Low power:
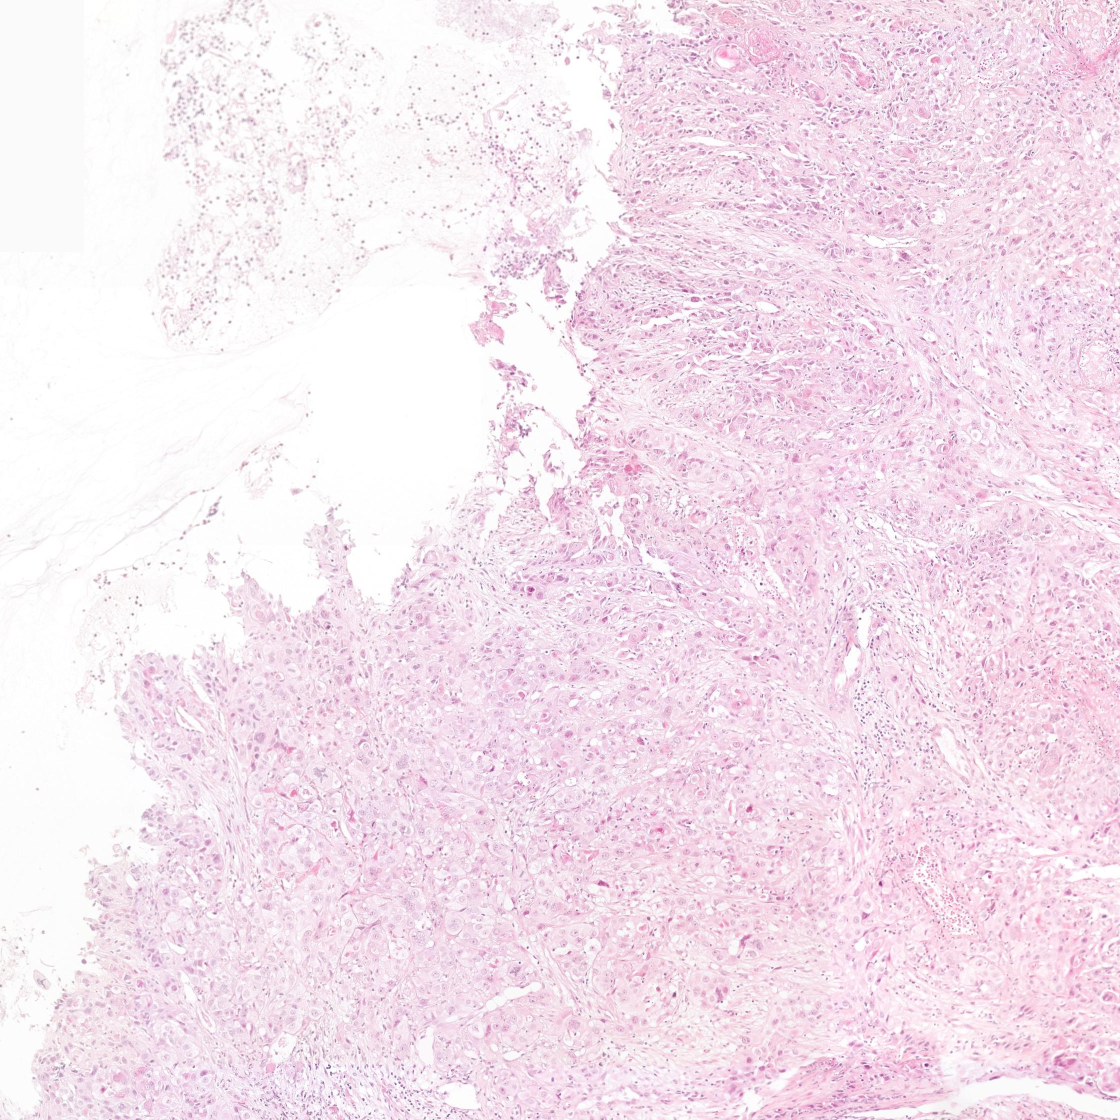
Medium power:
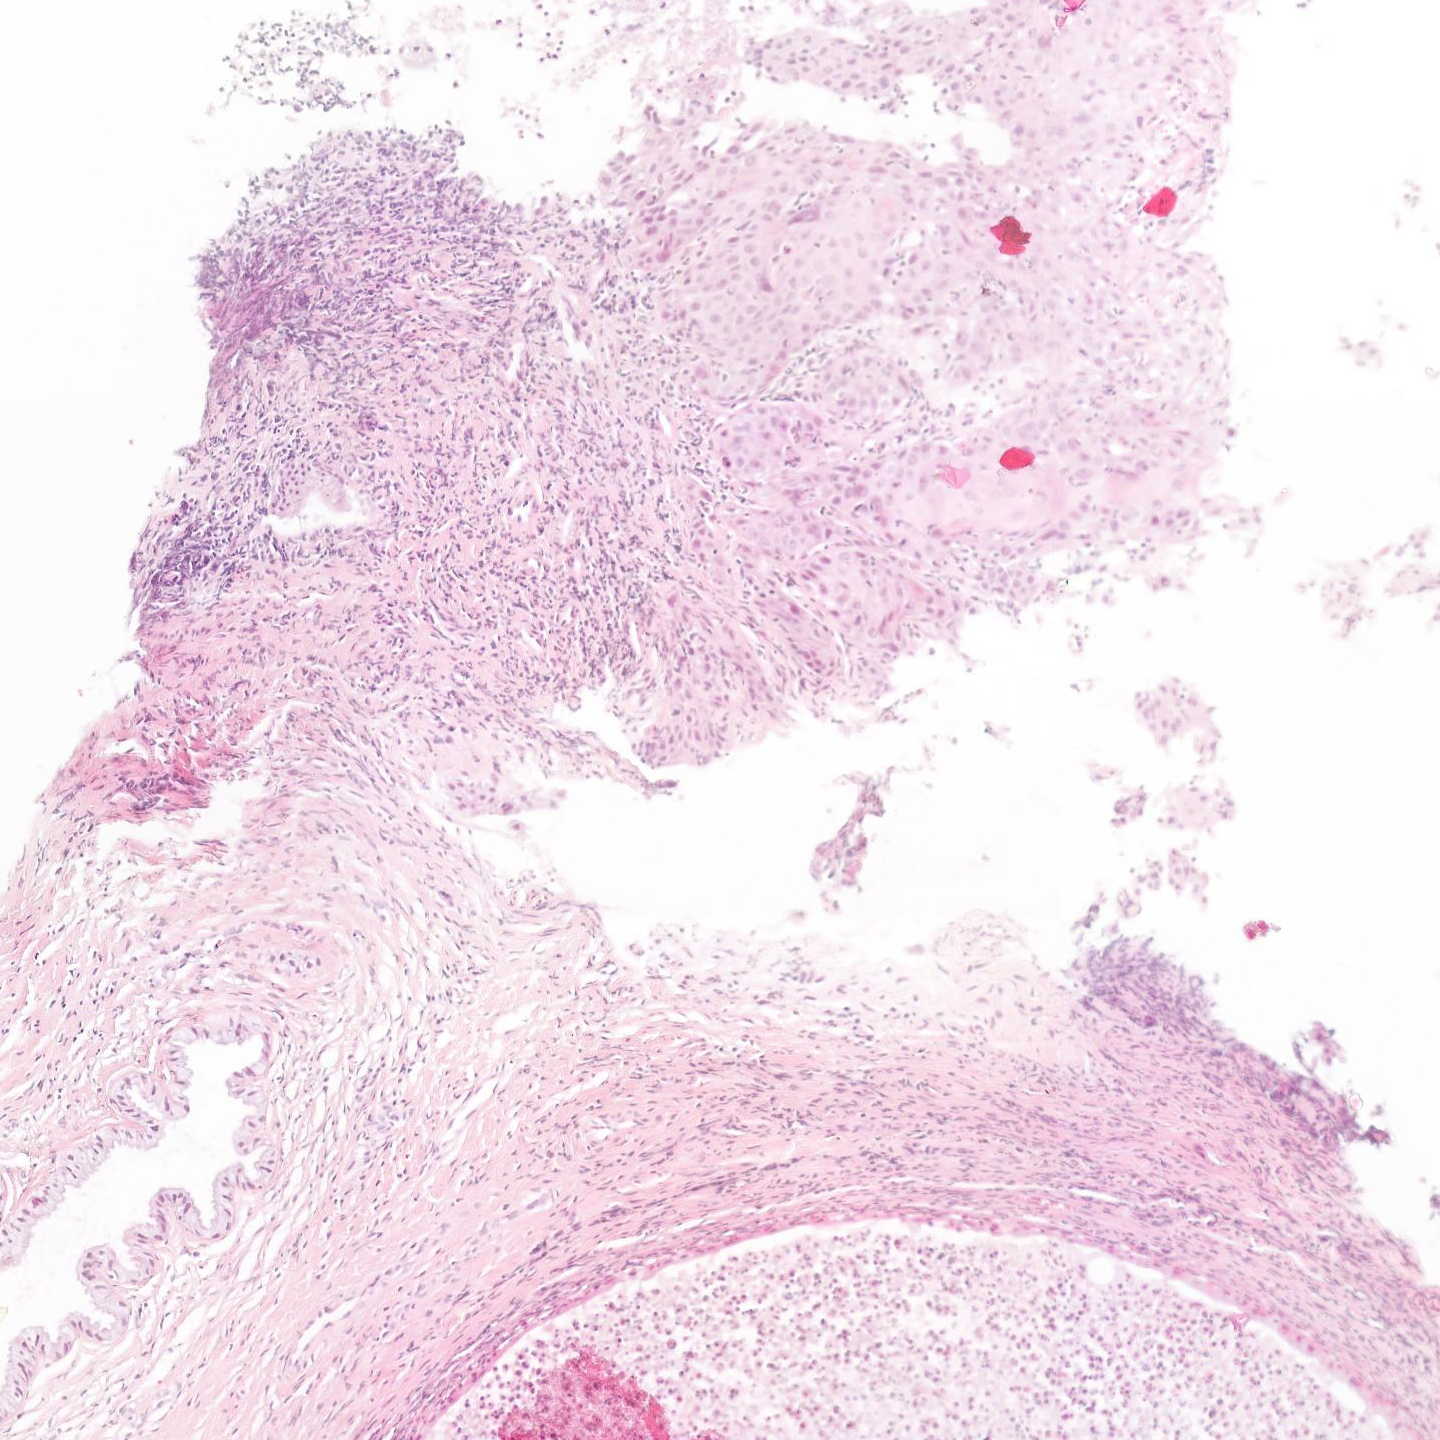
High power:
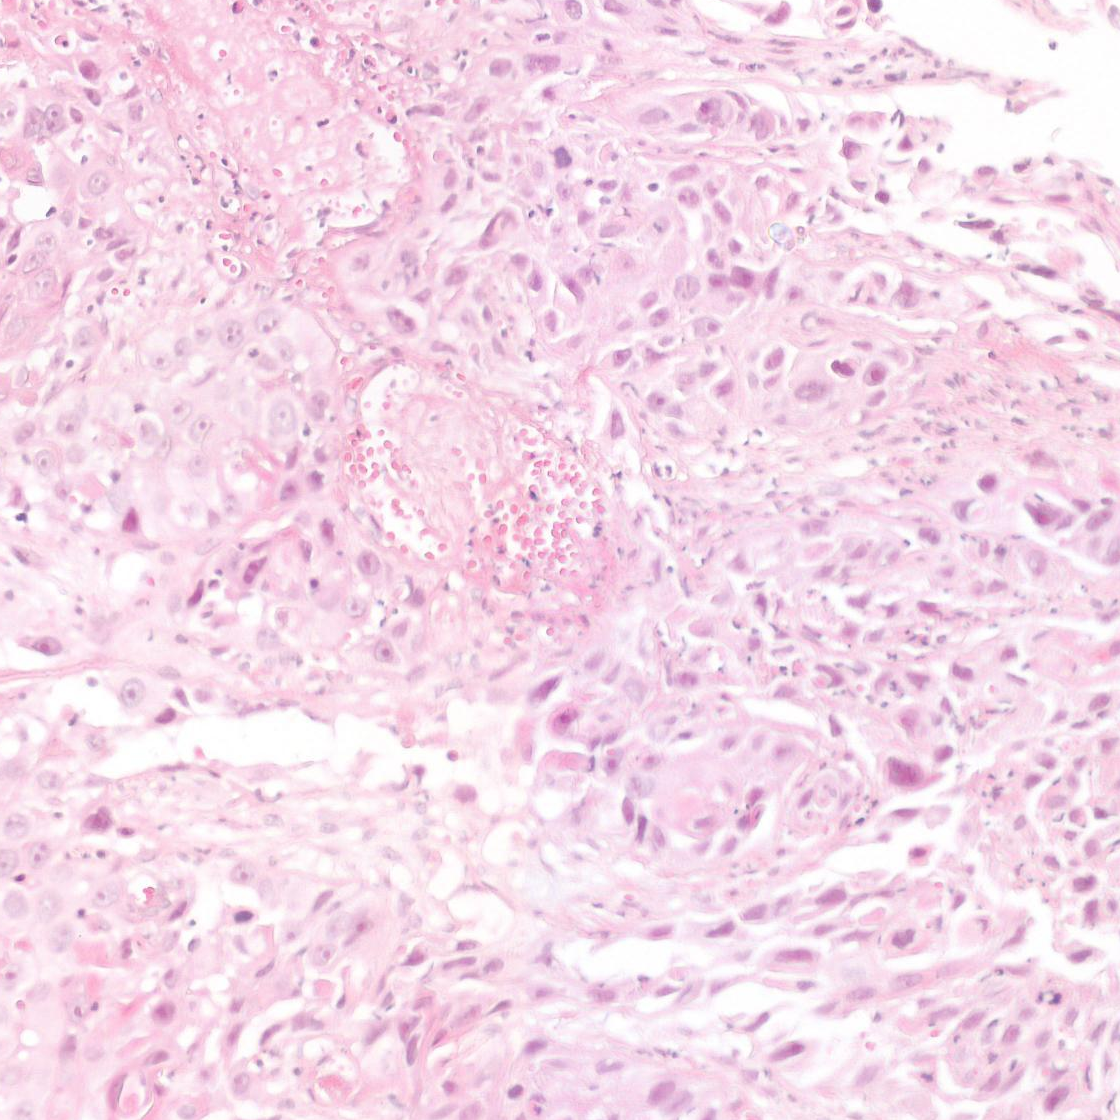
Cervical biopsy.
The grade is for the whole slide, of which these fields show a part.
Invasive cancer (squamous carcinoma).